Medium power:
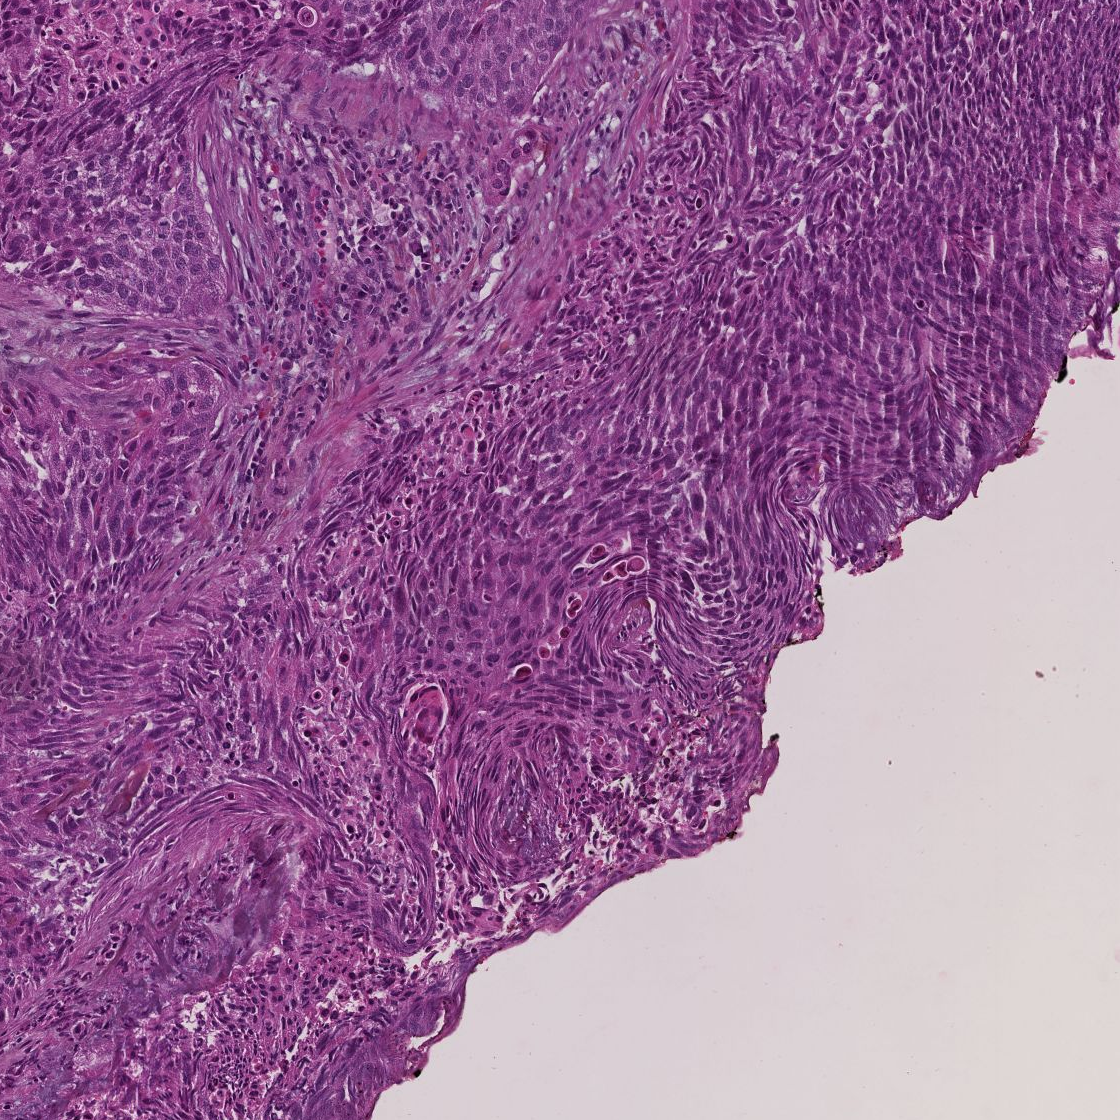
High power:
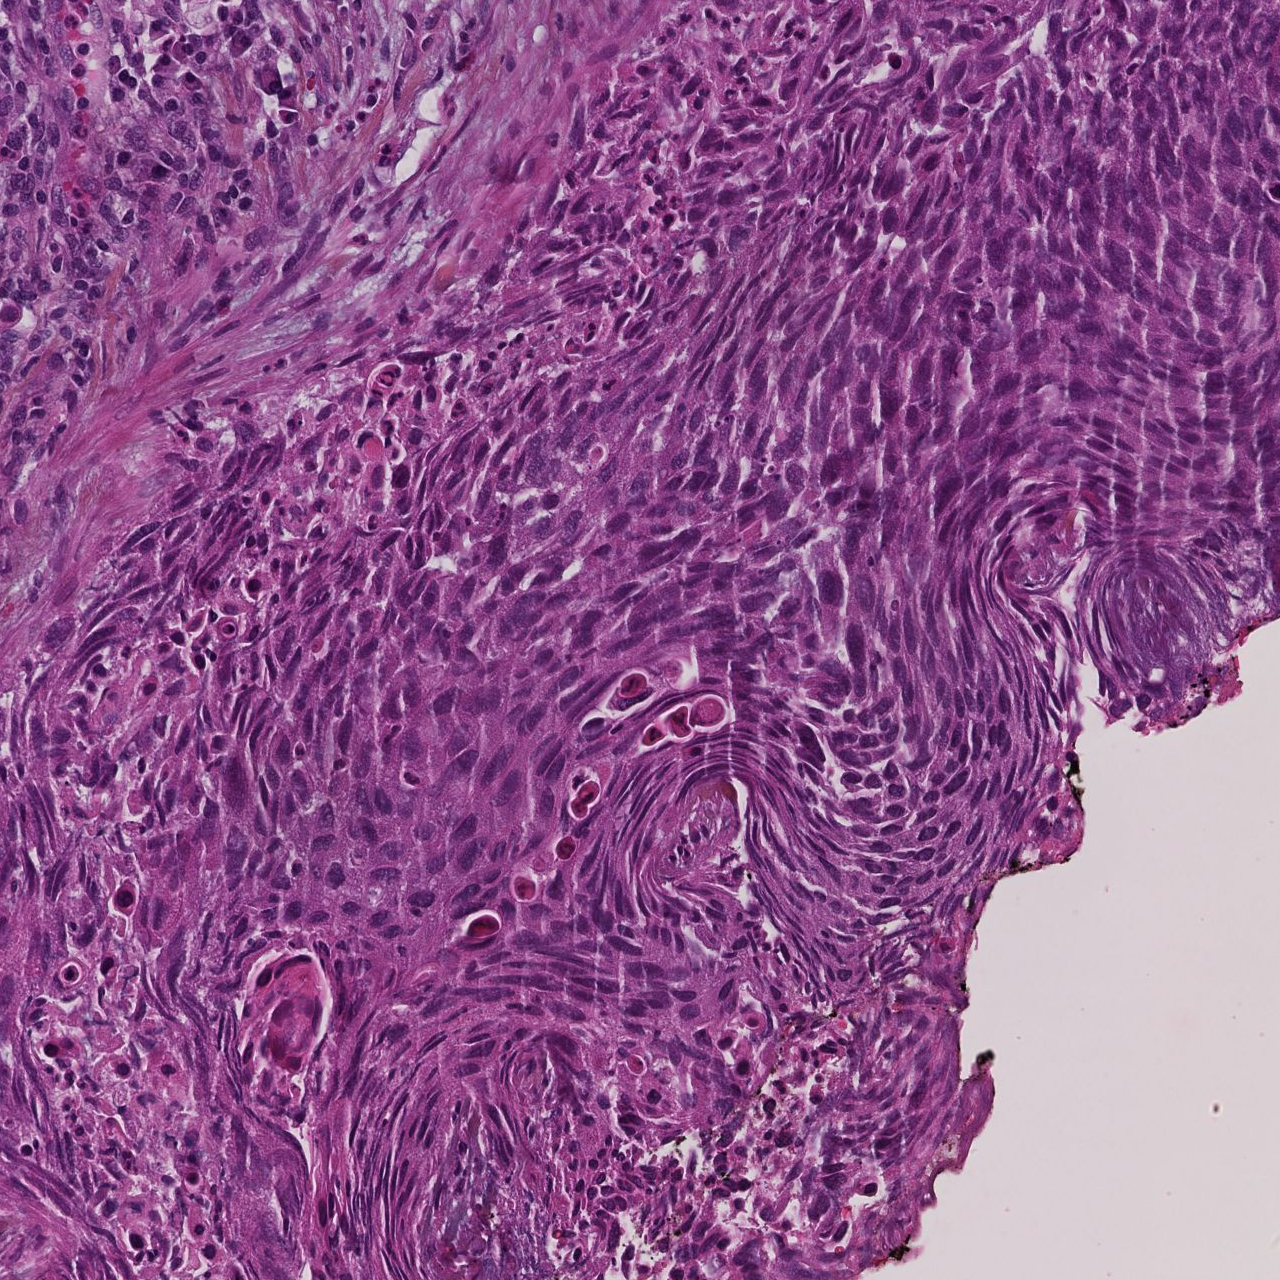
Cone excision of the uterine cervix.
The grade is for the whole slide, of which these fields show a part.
Slide grade: invasive cancer (squamous carcinoma).